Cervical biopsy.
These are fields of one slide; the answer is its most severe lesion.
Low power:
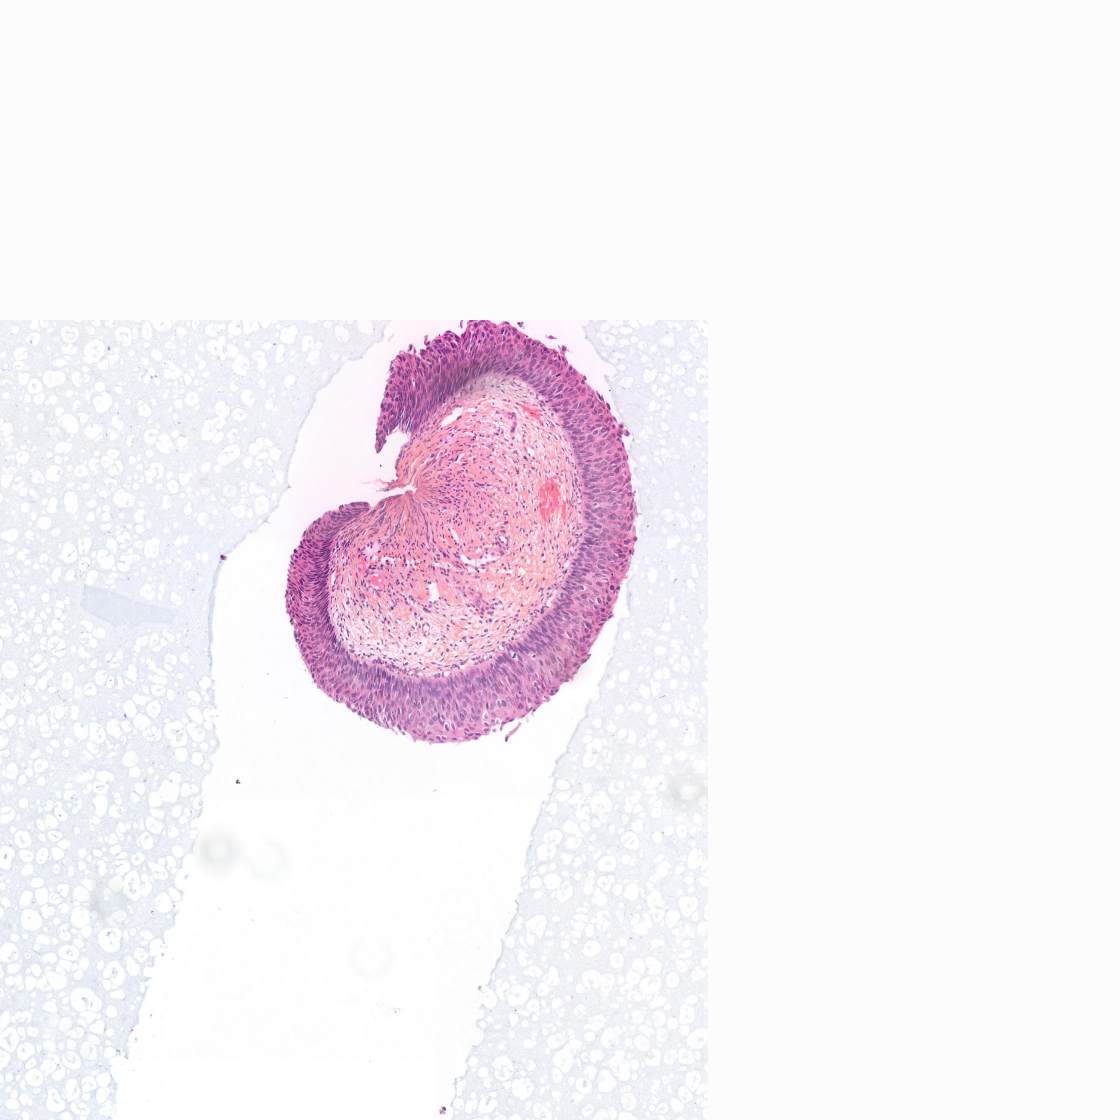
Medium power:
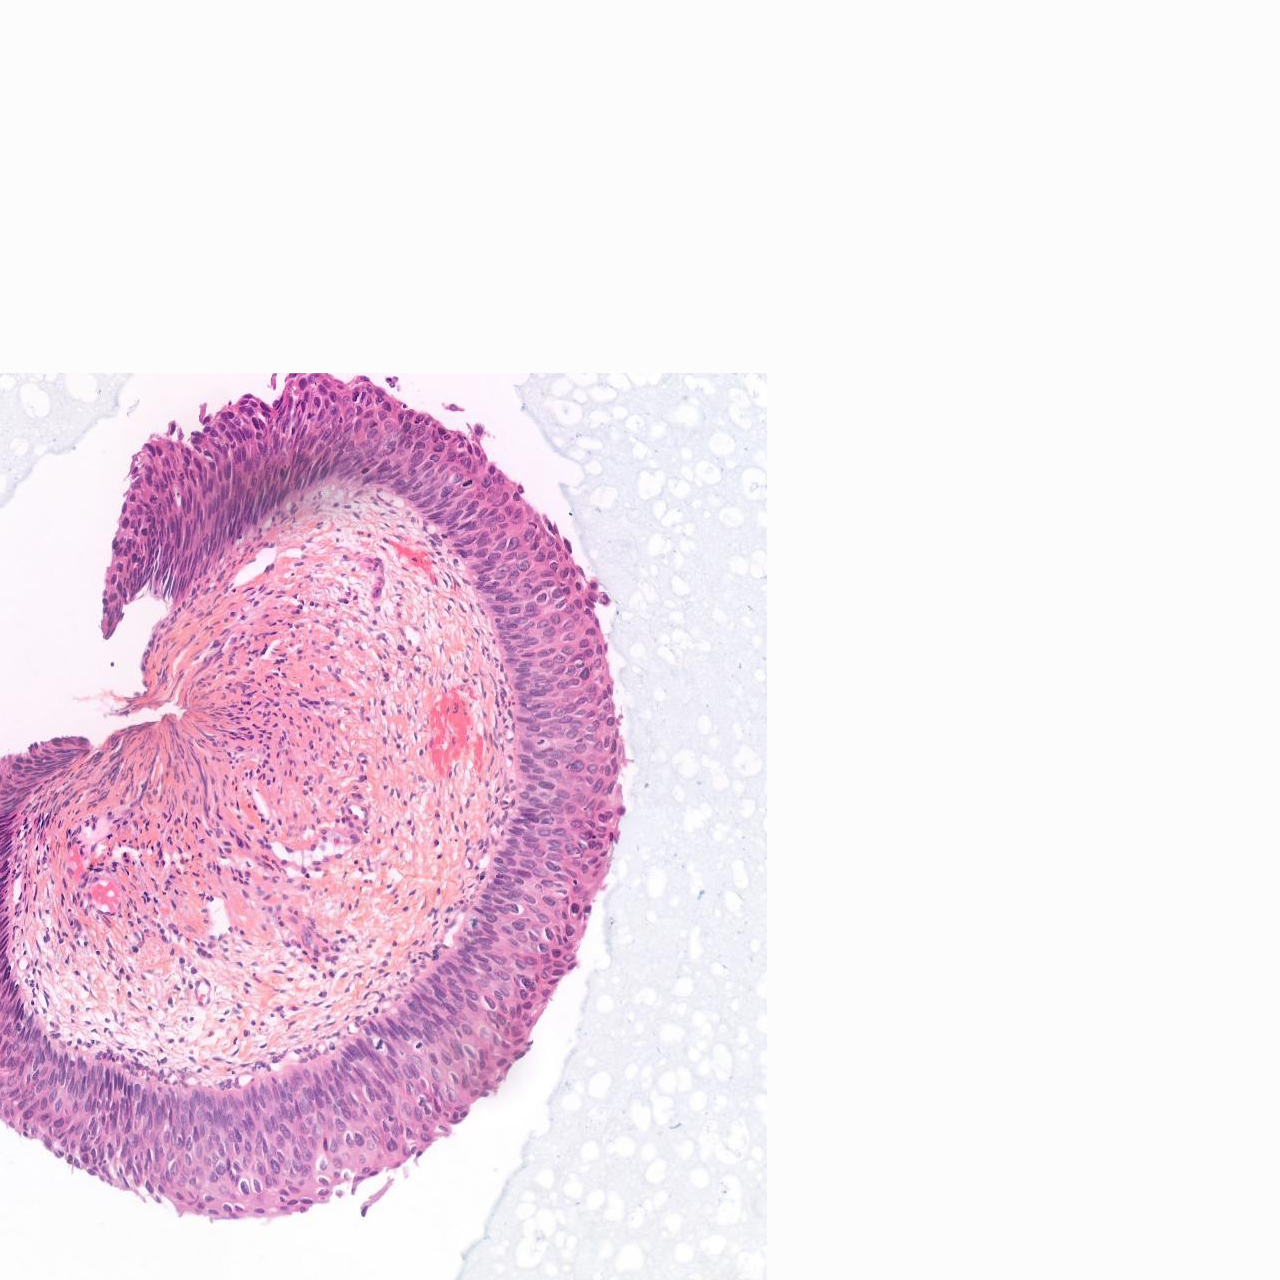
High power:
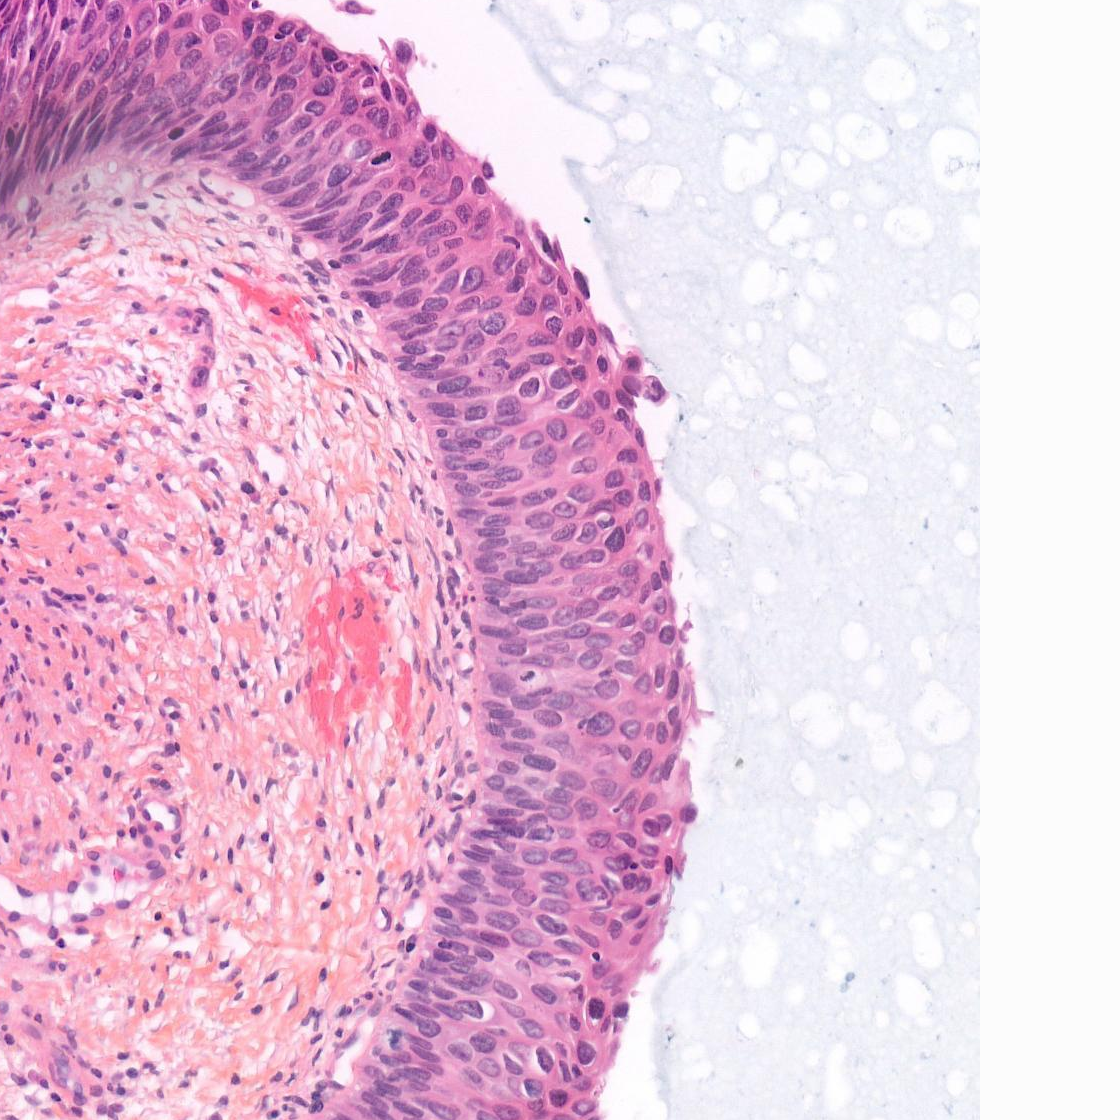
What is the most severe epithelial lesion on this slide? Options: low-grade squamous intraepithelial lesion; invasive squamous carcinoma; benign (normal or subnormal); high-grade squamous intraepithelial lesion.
High-grade squamous intraepithelial lesion.